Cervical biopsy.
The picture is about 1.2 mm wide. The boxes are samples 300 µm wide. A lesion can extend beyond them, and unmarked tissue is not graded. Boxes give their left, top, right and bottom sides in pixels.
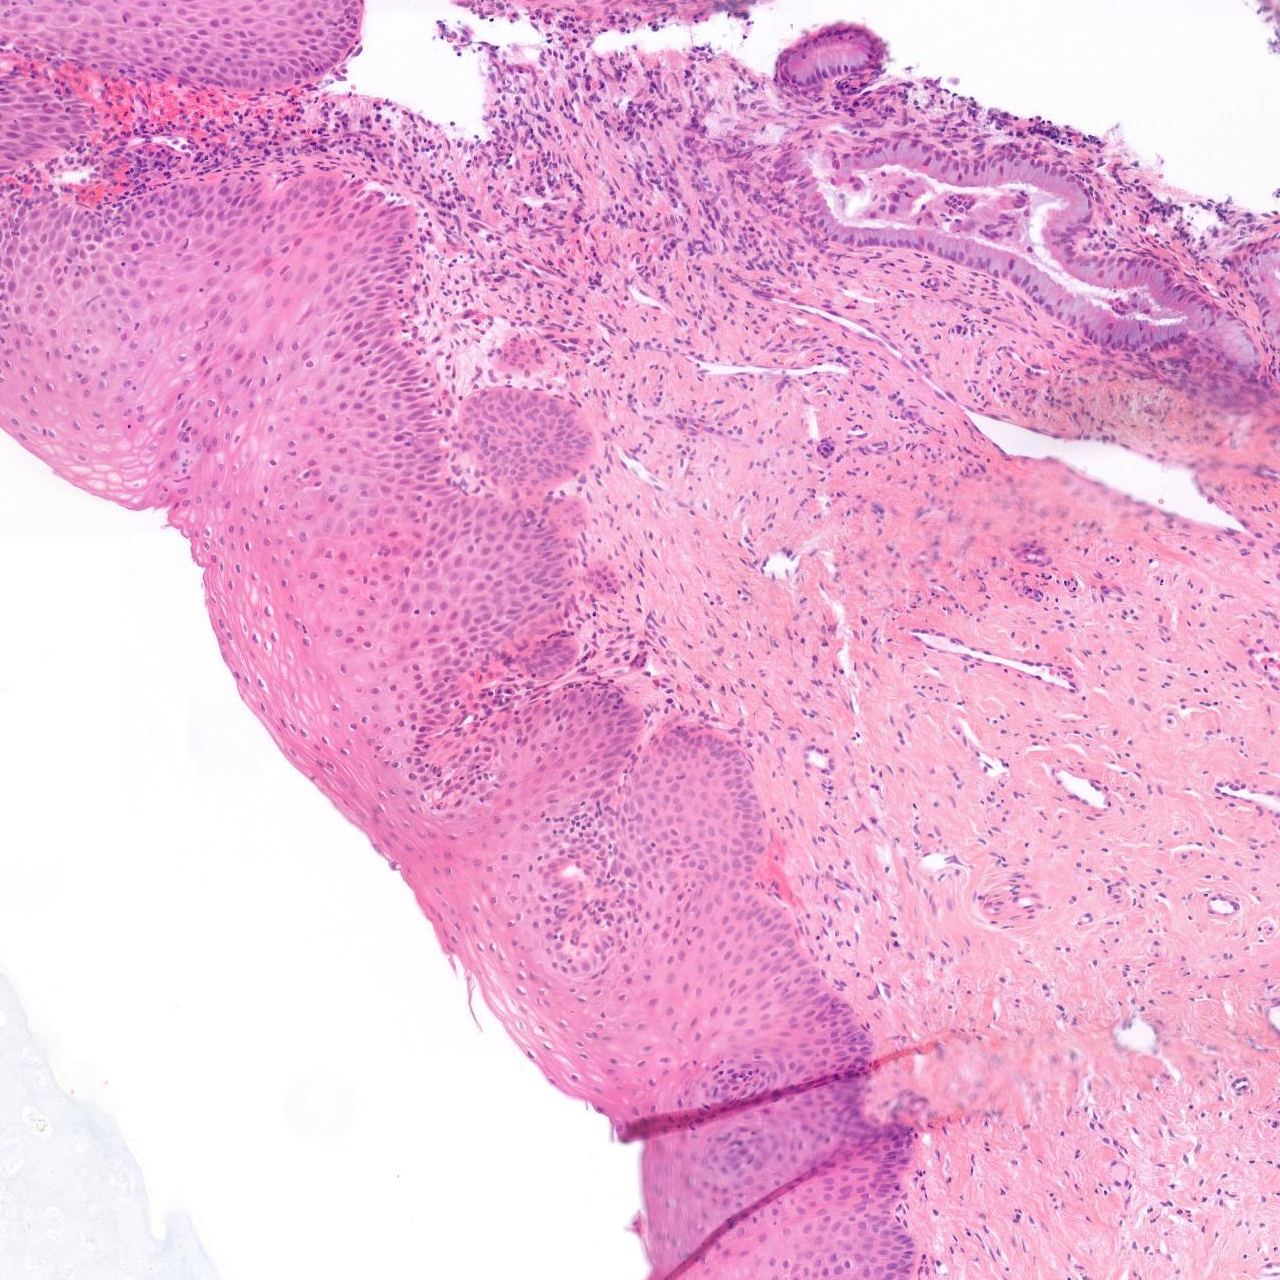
Benign: left=248, top=192, right=558, bottom=501; left=586, top=618, right=896, bottom=927